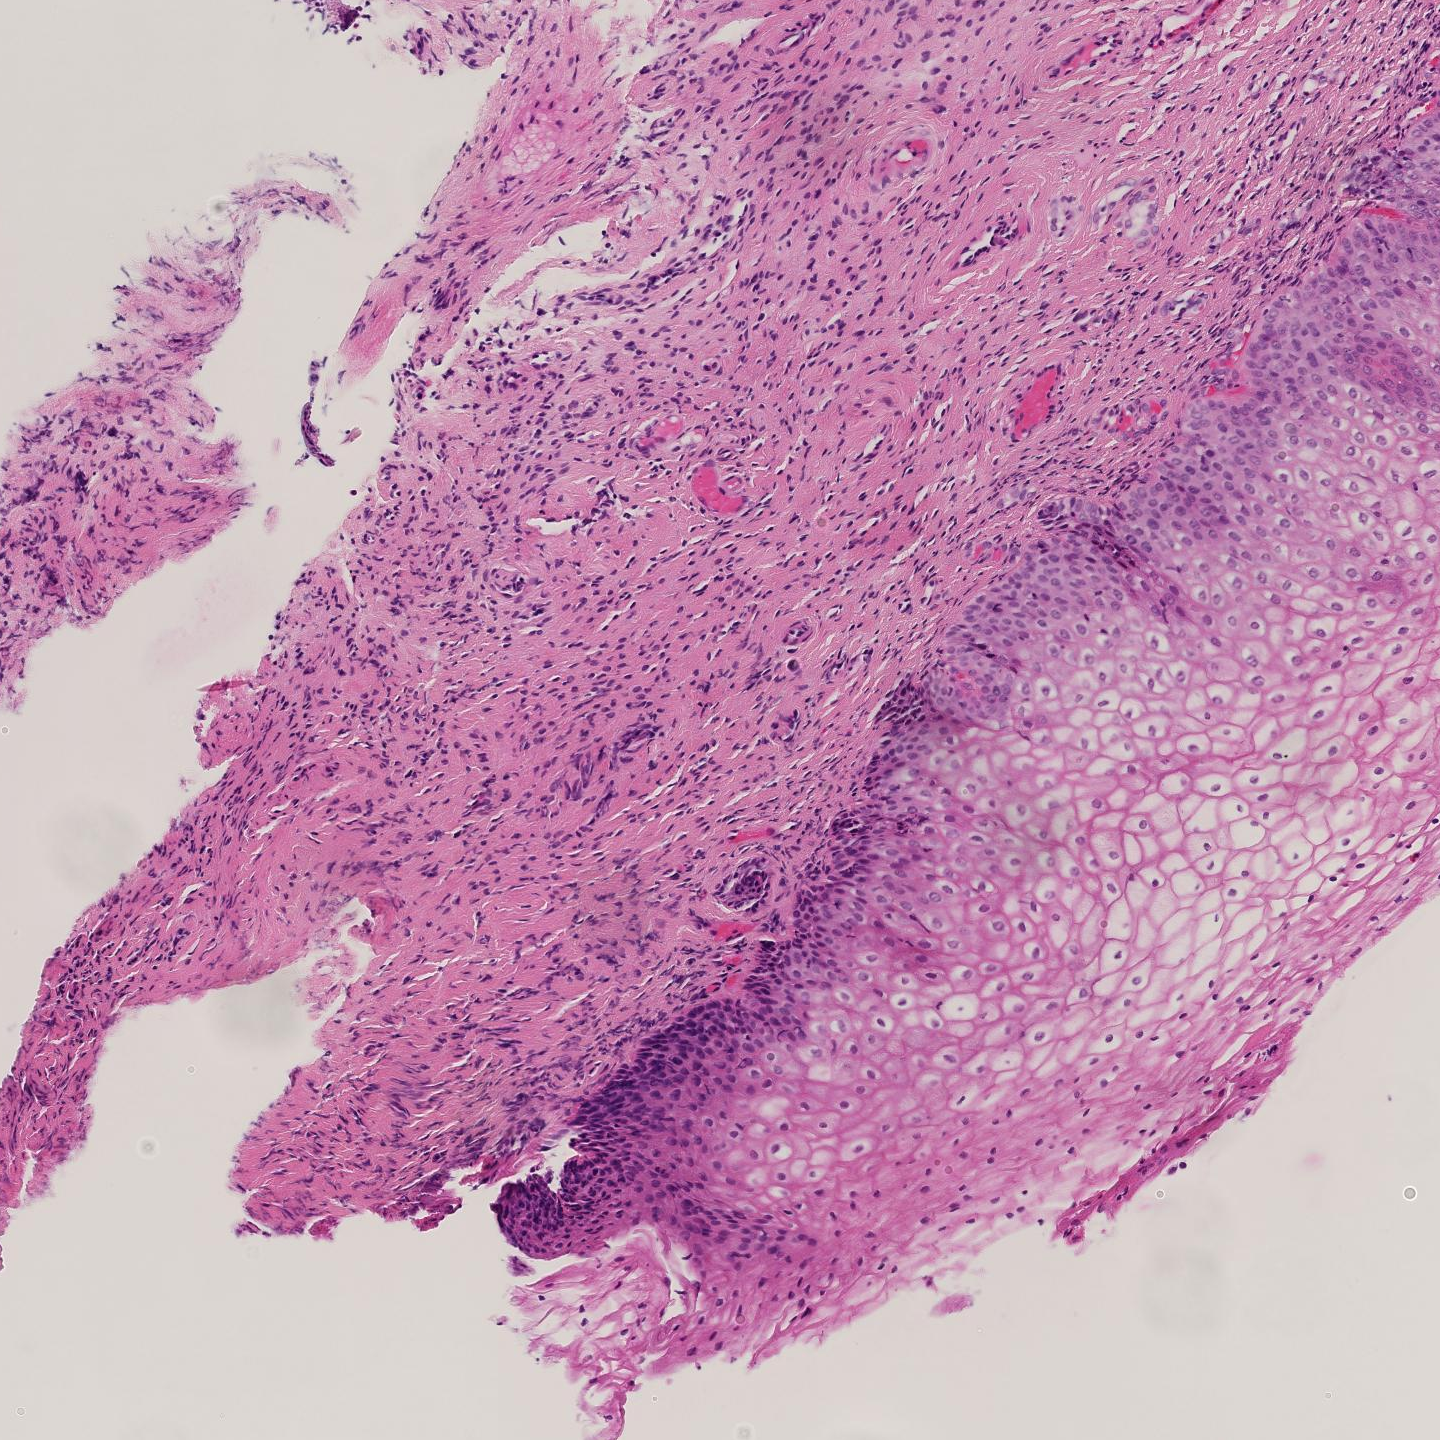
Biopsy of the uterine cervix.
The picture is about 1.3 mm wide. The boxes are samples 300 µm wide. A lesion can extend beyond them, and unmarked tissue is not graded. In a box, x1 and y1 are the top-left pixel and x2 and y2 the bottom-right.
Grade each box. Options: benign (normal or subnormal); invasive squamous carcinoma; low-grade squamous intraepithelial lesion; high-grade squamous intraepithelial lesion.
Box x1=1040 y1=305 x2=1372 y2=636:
Benign (normal or subnormal).
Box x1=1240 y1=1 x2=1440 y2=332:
Benign (normal or subnormal).
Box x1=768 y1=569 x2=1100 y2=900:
Benign (normal or subnormal).
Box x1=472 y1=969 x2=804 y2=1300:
Benign (normal or subnormal).